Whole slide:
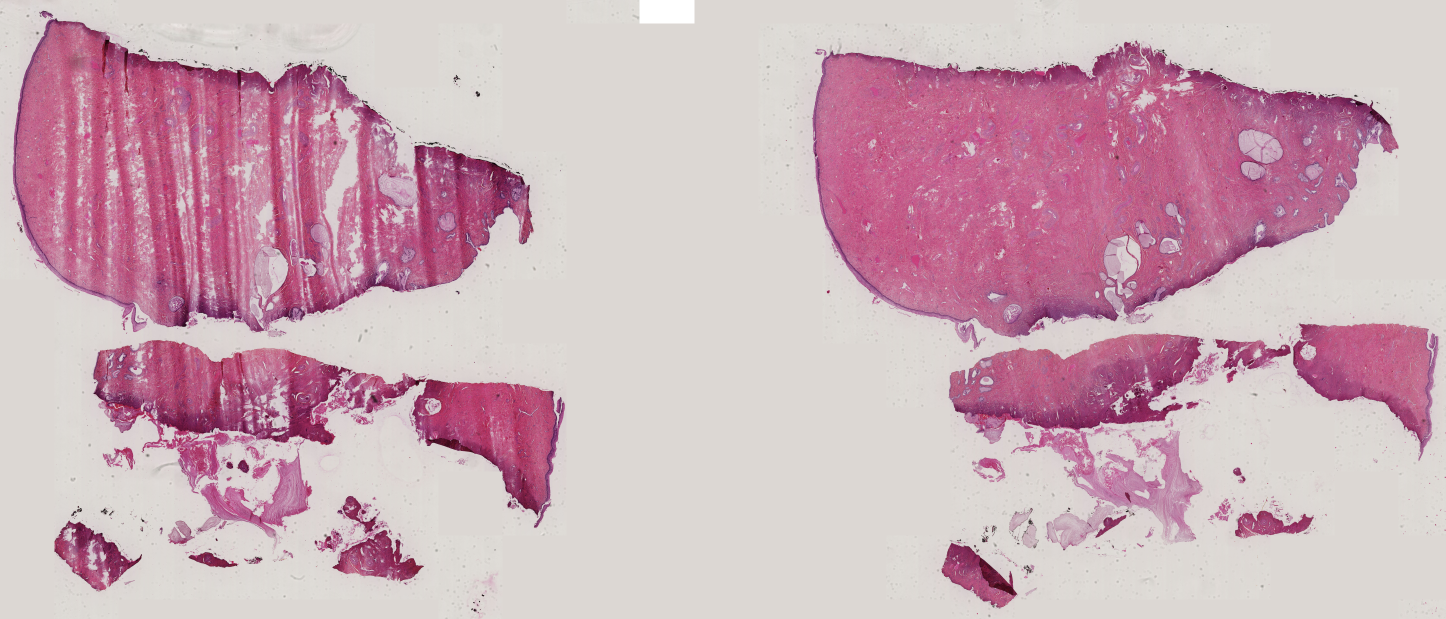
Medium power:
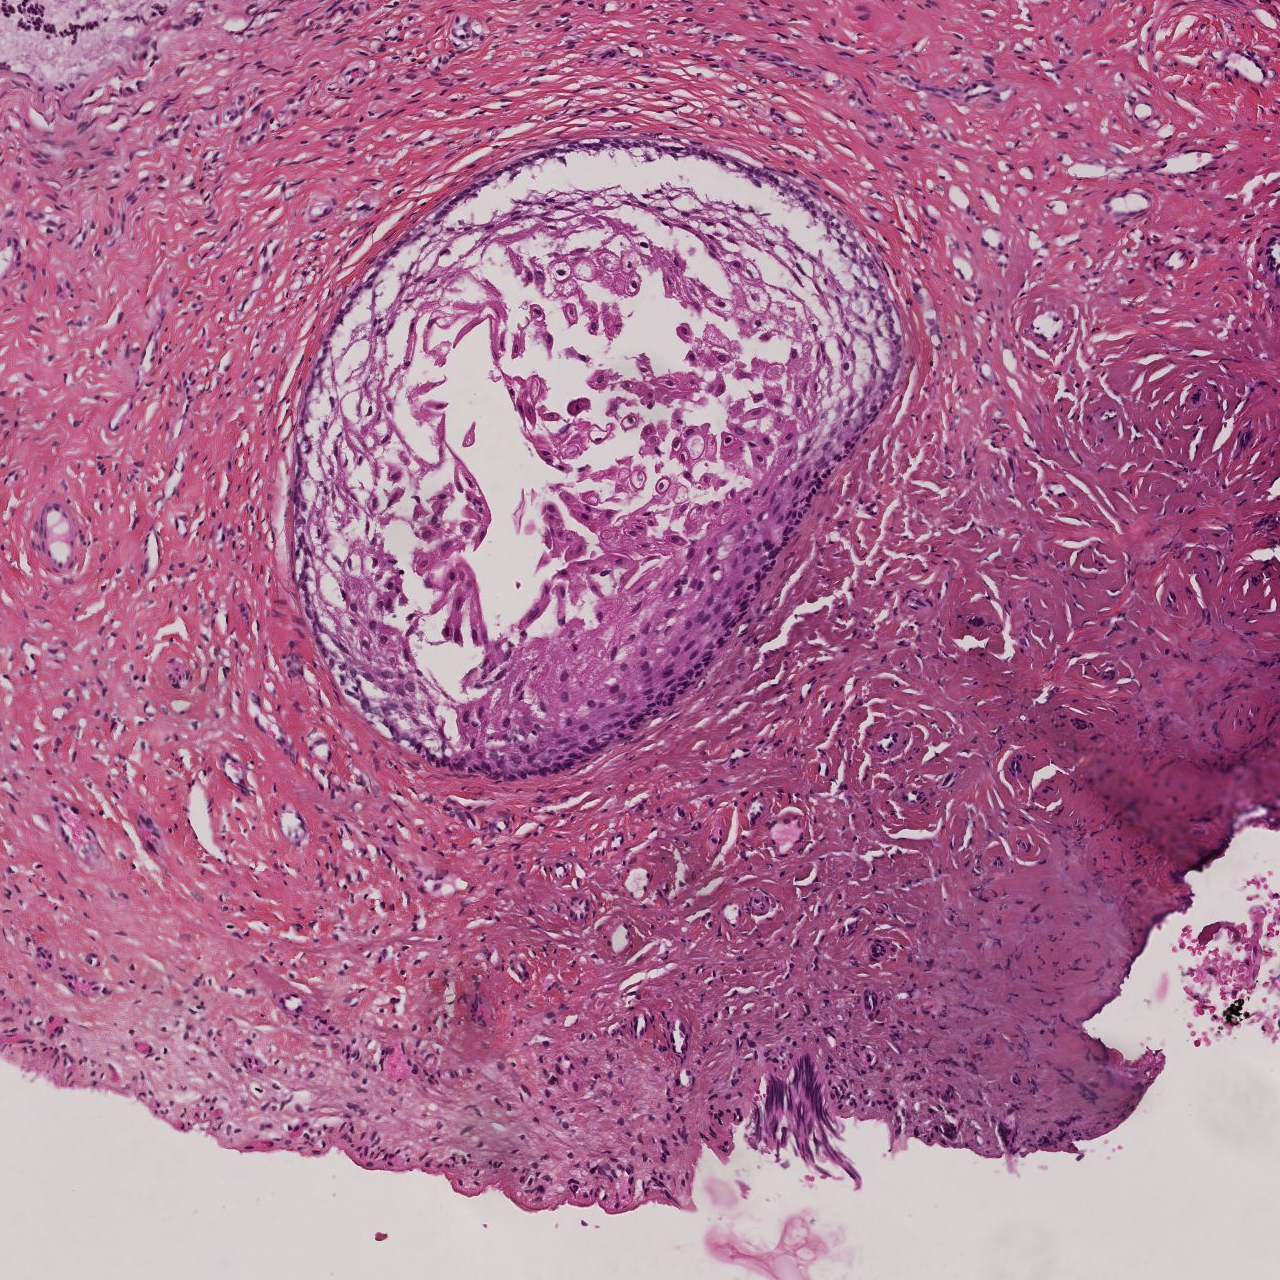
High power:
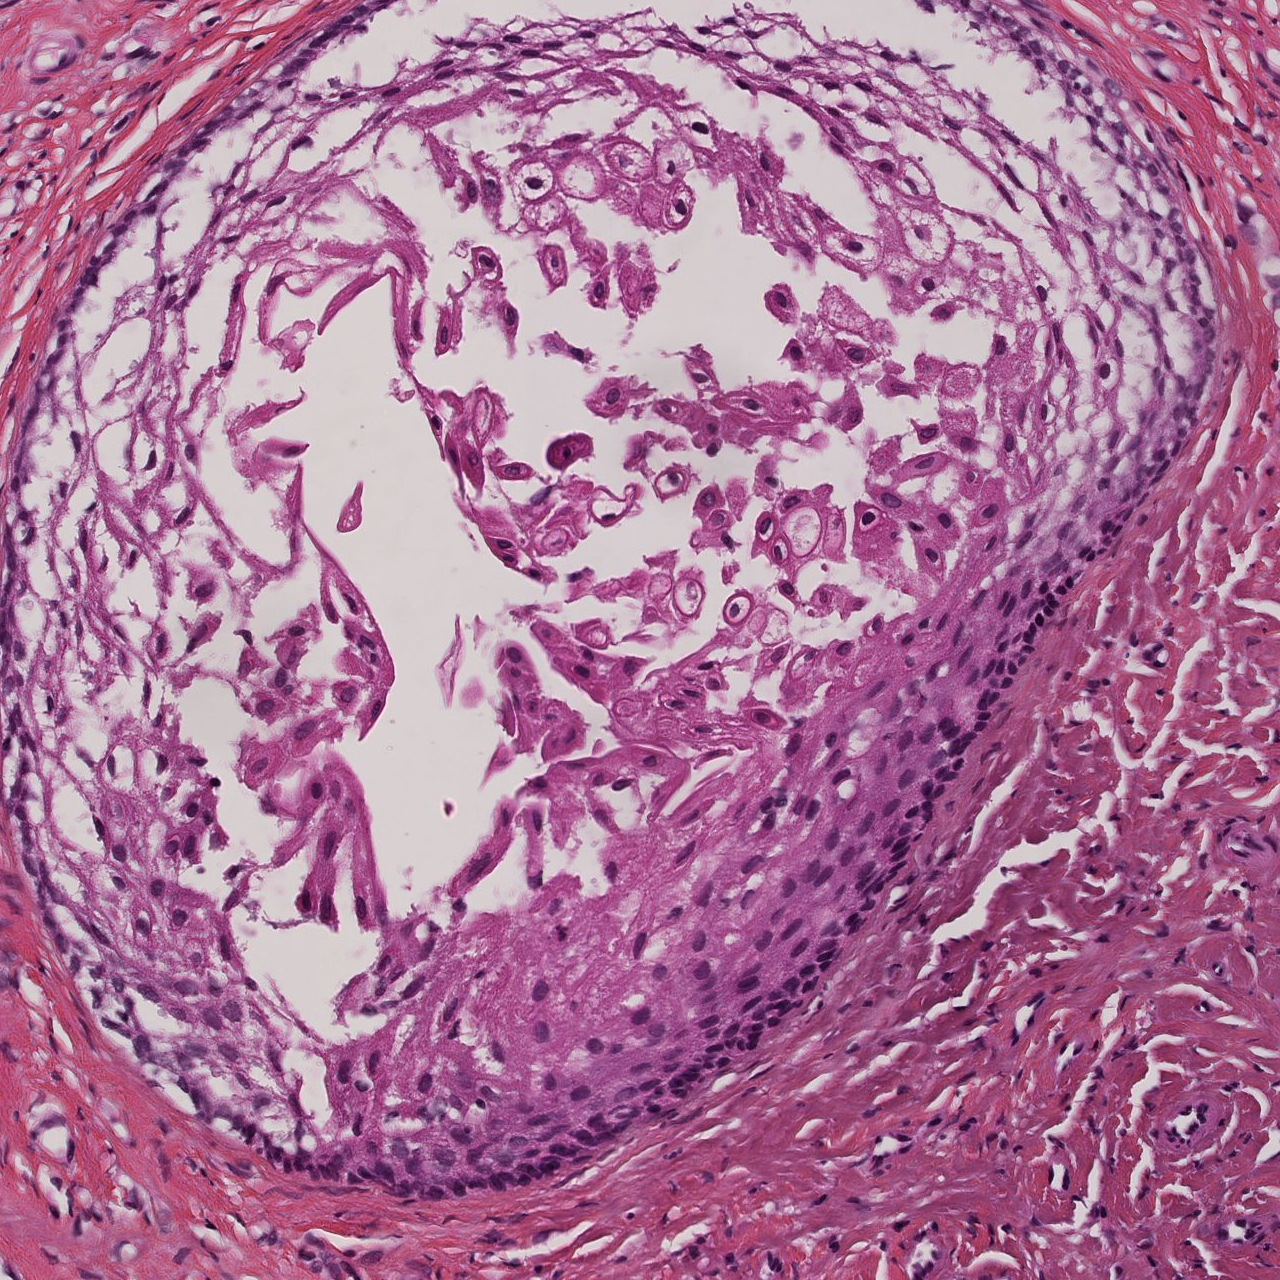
Cone excision of the uterine cervix.
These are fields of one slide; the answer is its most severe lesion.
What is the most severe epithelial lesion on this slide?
Low-grade squamous intraepithelial lesion.